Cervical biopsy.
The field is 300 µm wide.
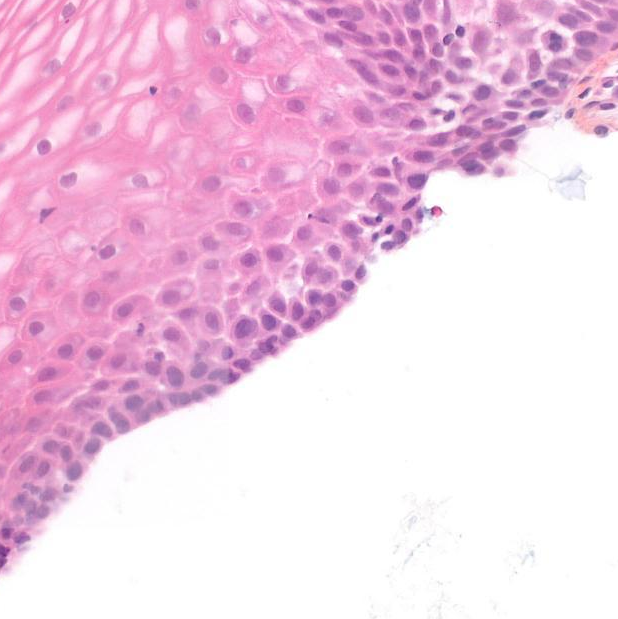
Benign.